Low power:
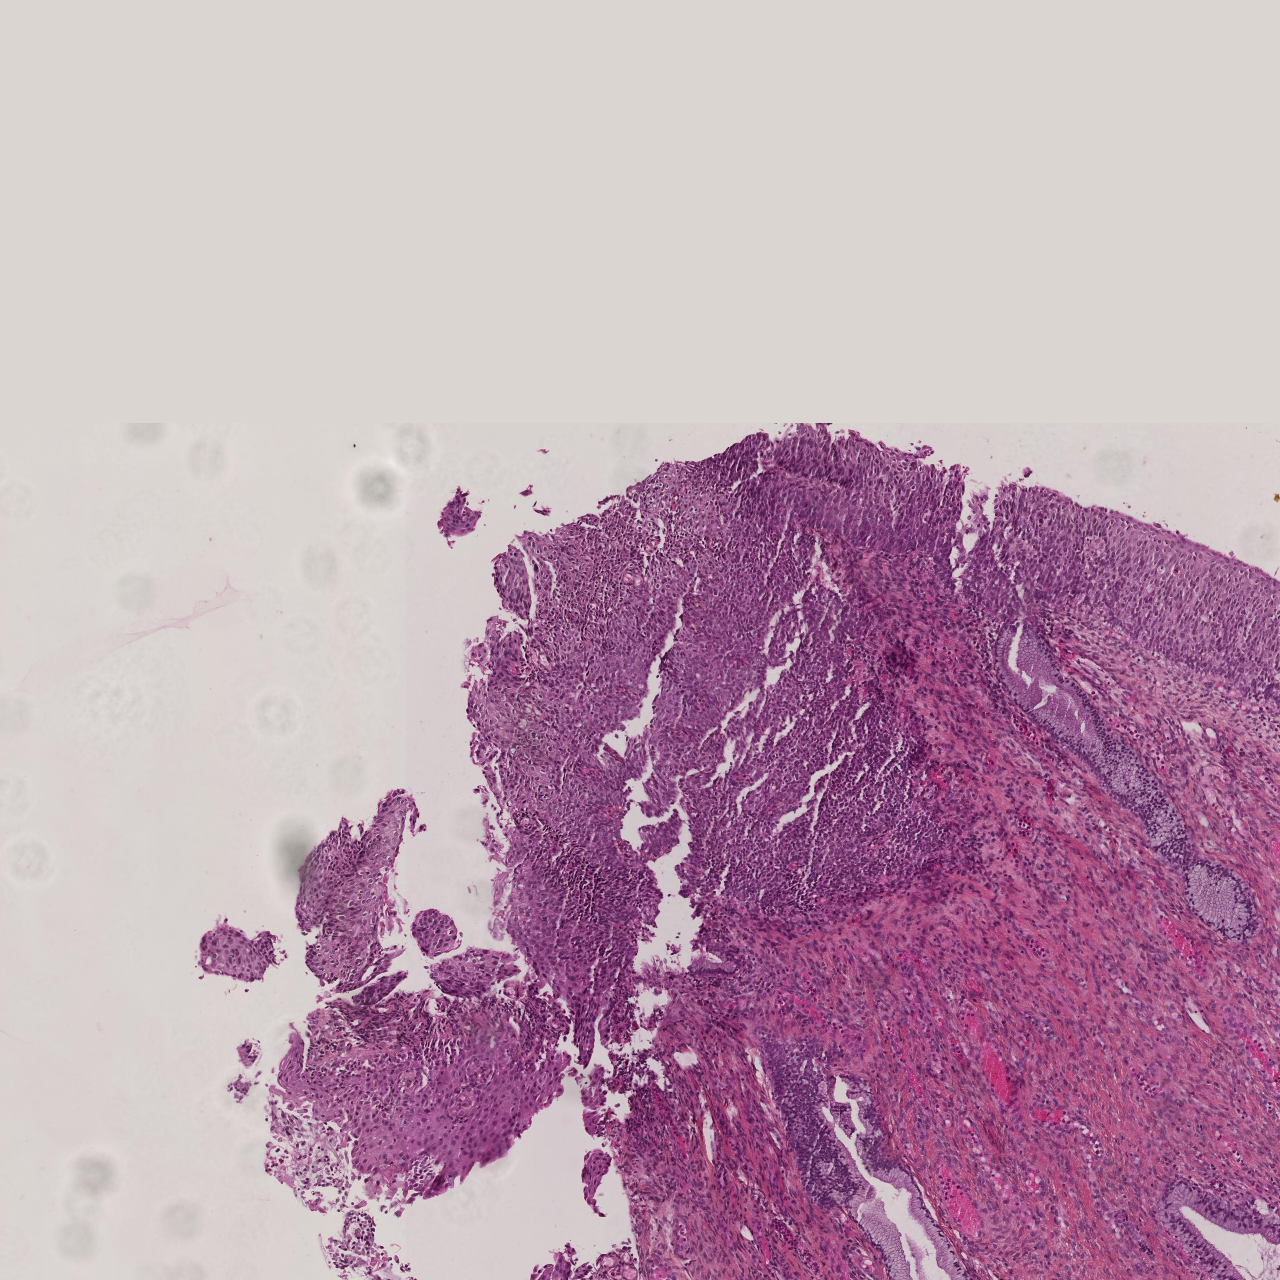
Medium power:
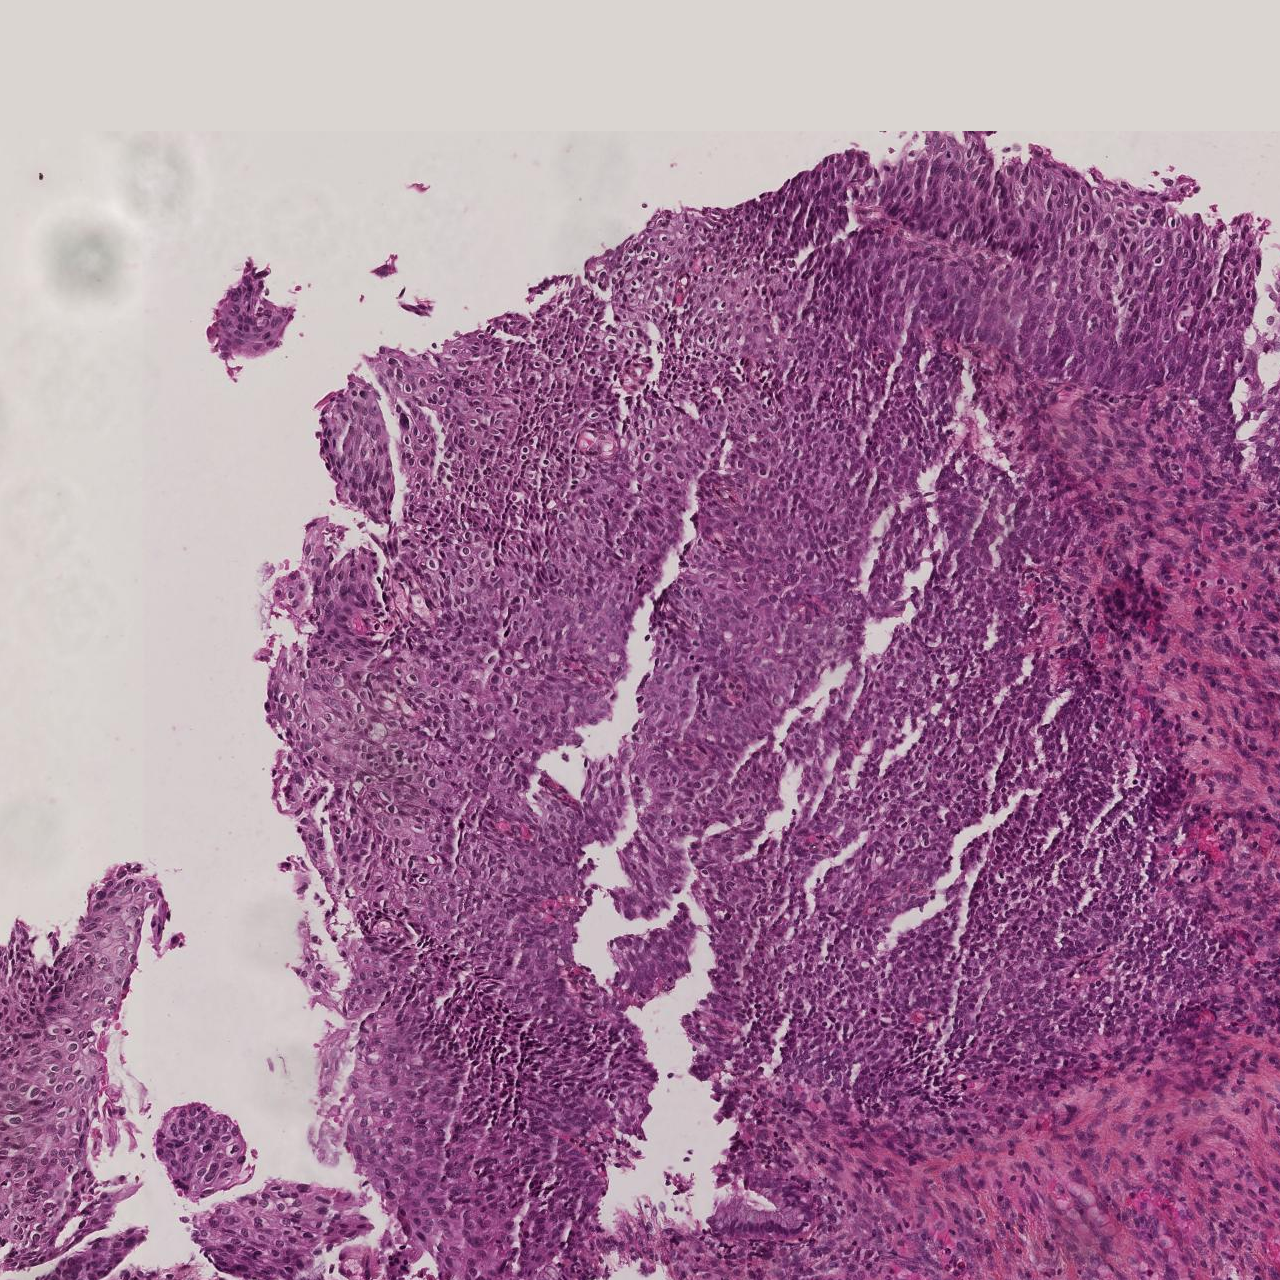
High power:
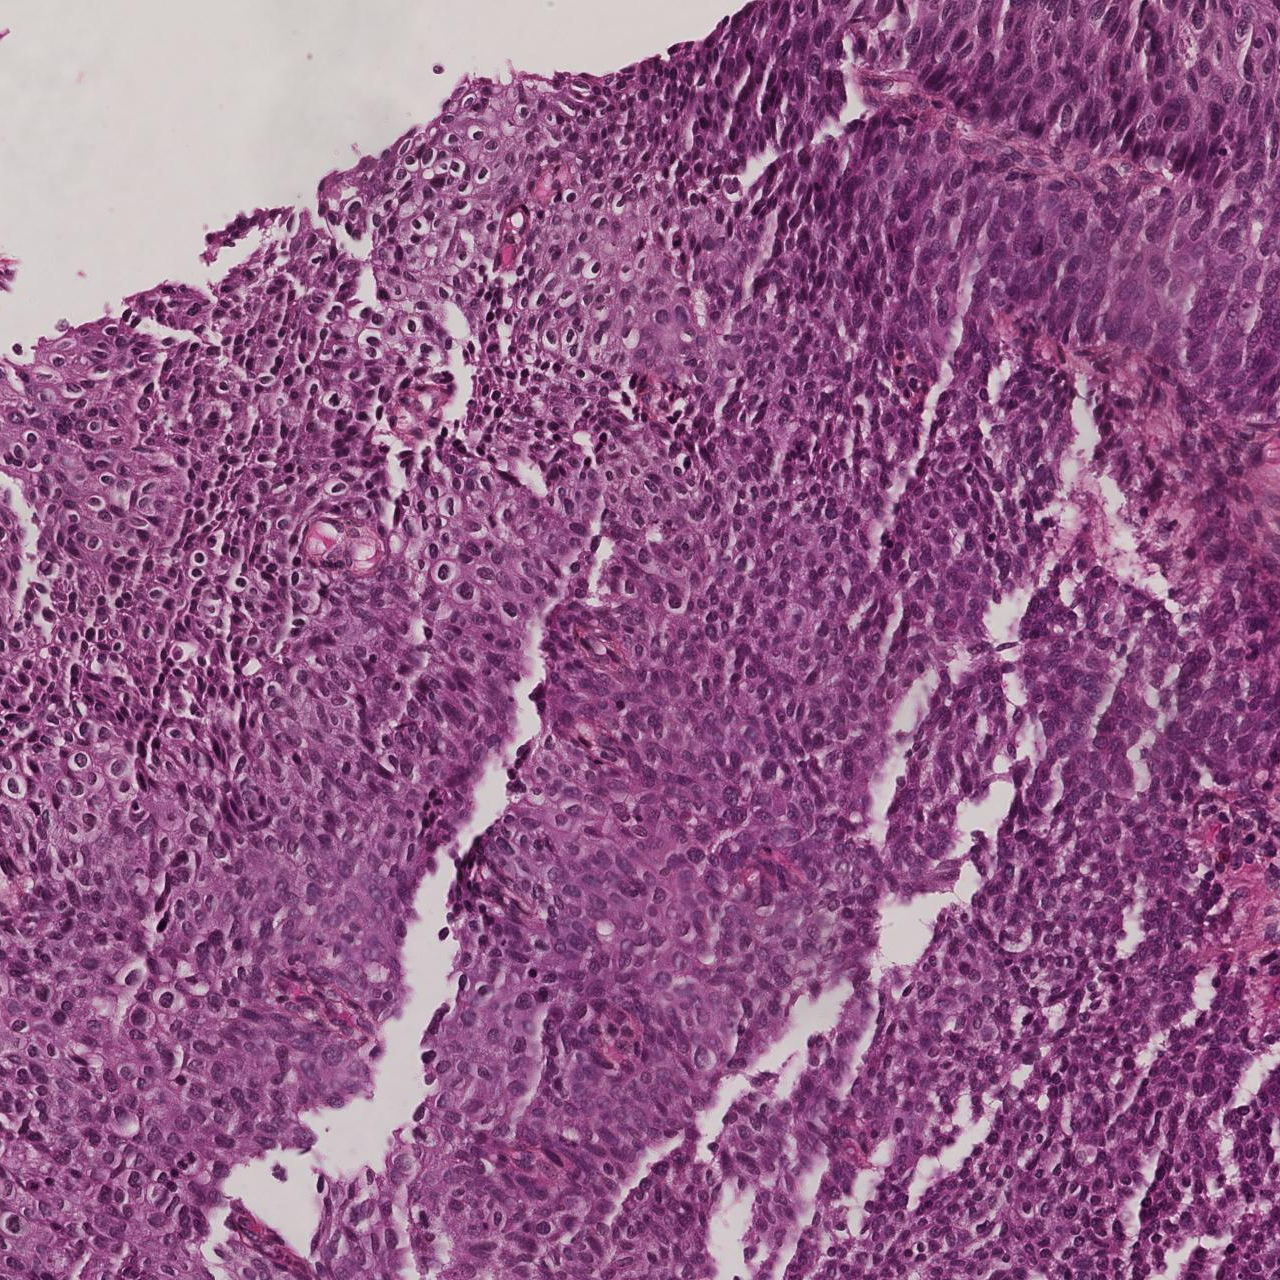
Biopsy of the uterine cervix.
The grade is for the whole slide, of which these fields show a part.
Slide grade: high-grade squamous intraepithelial lesion.